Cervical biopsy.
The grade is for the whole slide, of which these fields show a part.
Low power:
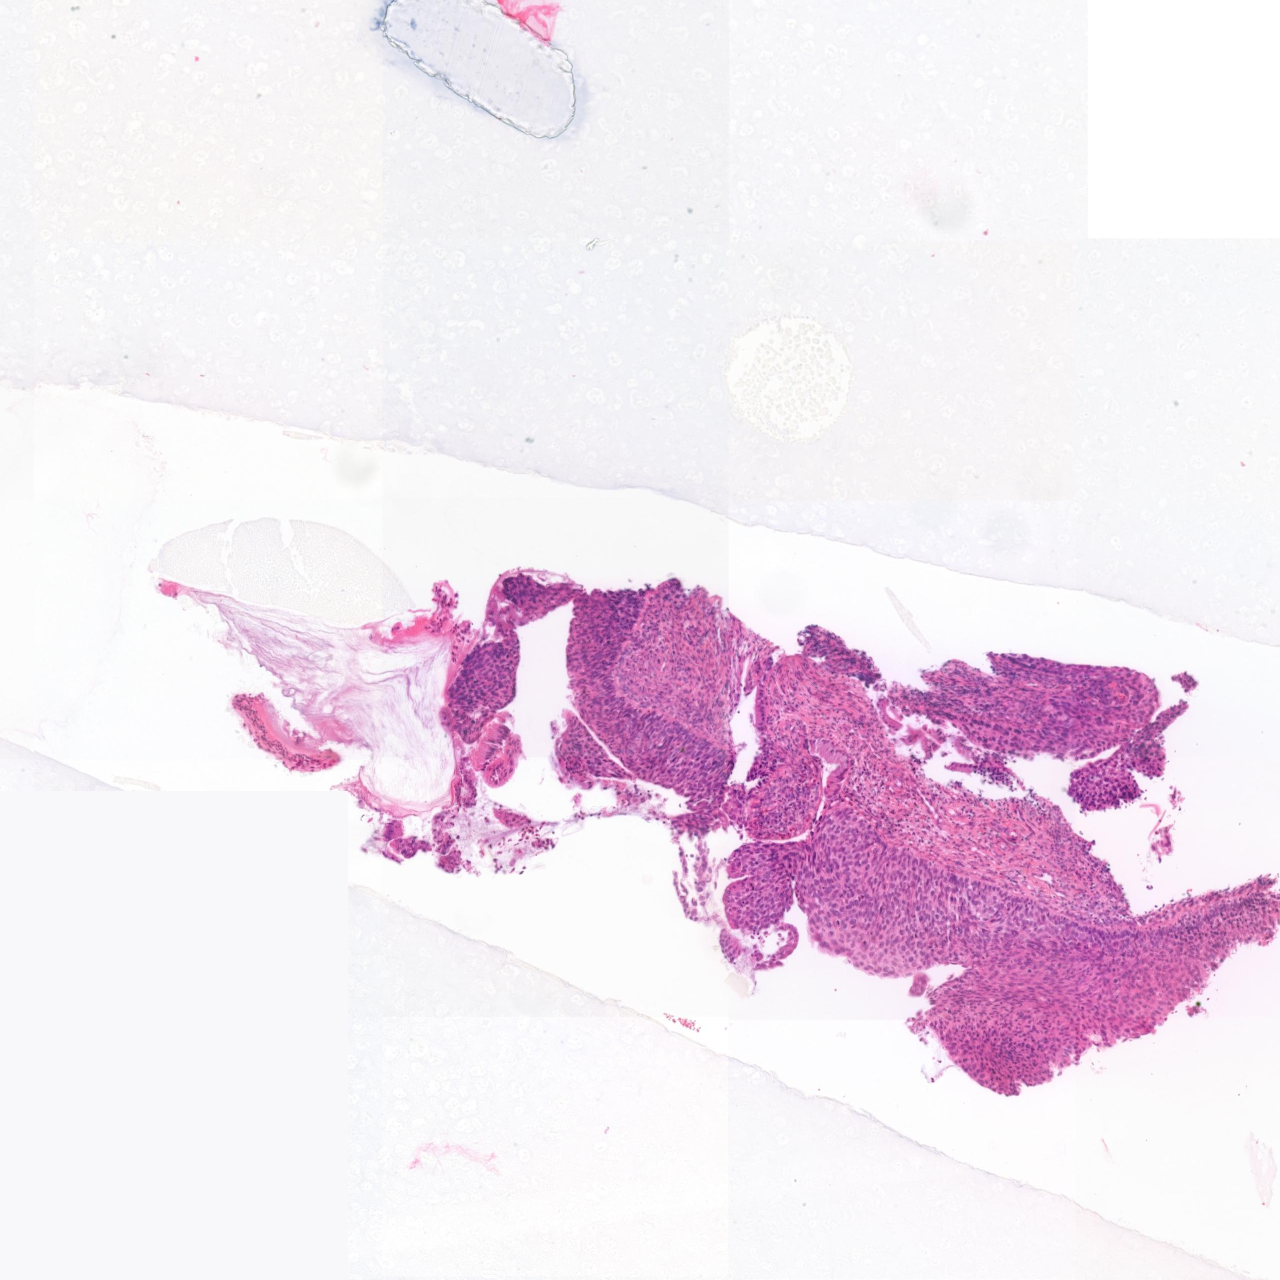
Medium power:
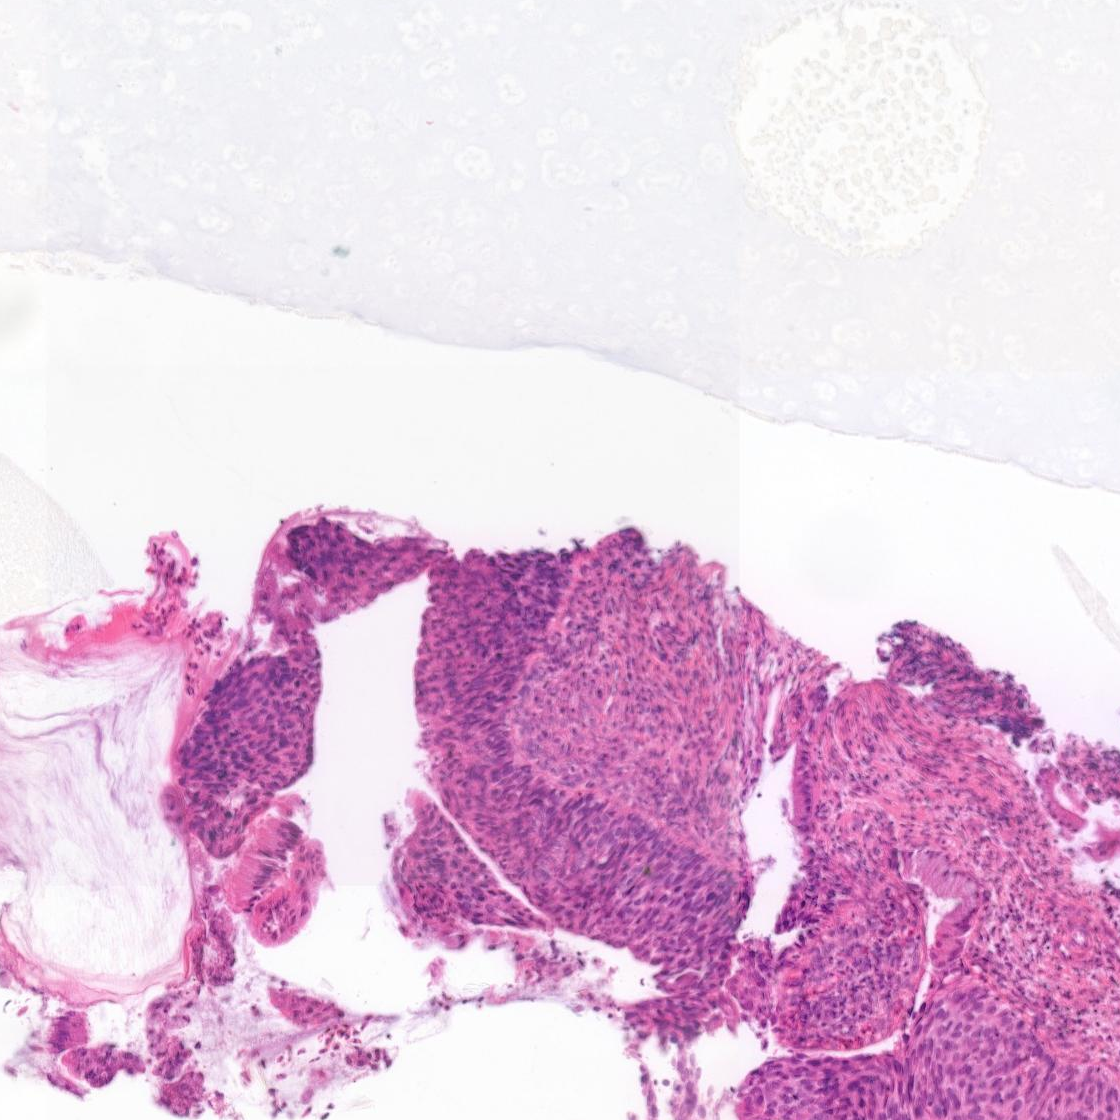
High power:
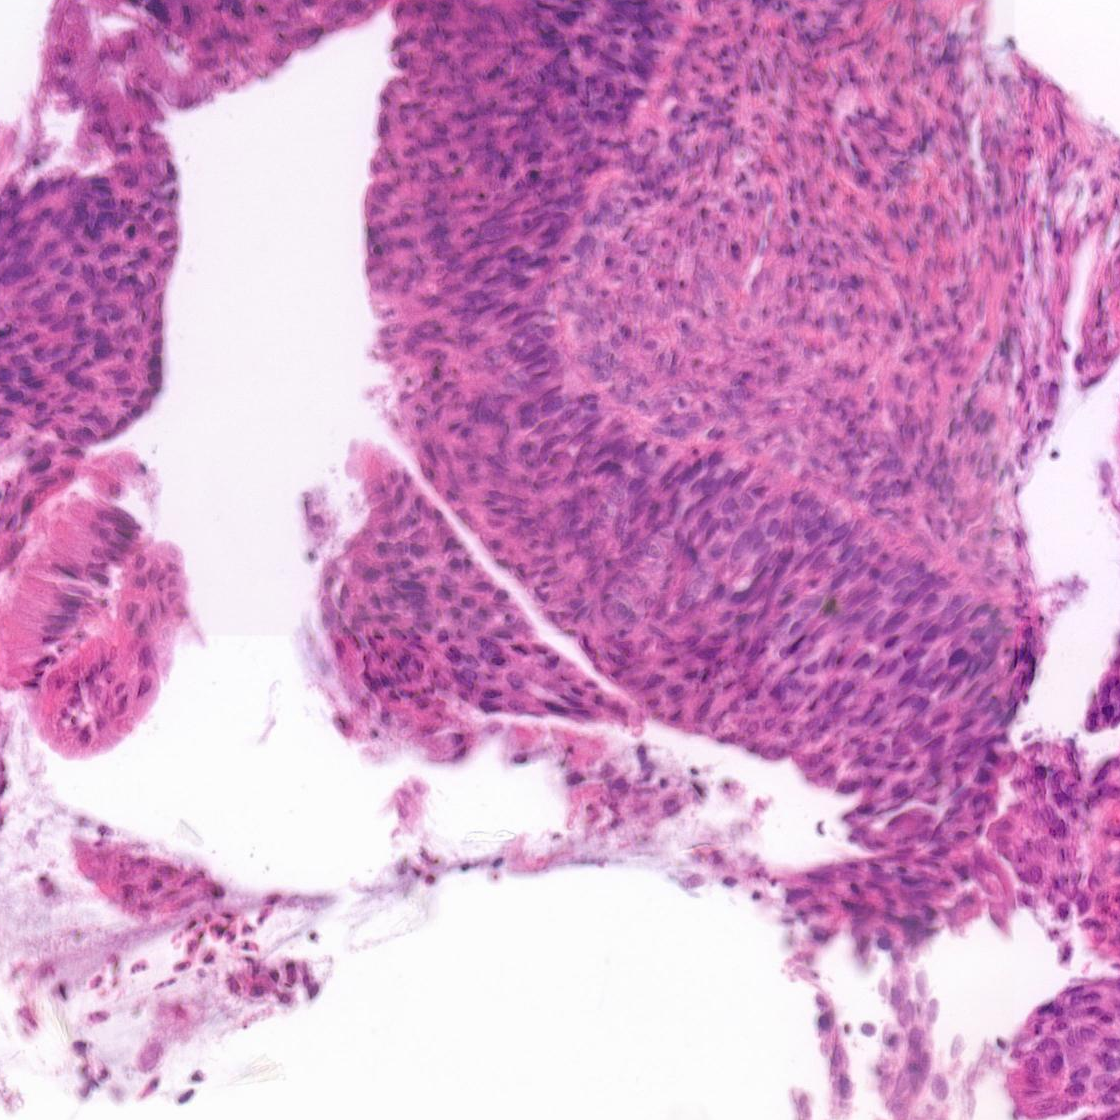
High-grade squamous intraepithelial lesion.